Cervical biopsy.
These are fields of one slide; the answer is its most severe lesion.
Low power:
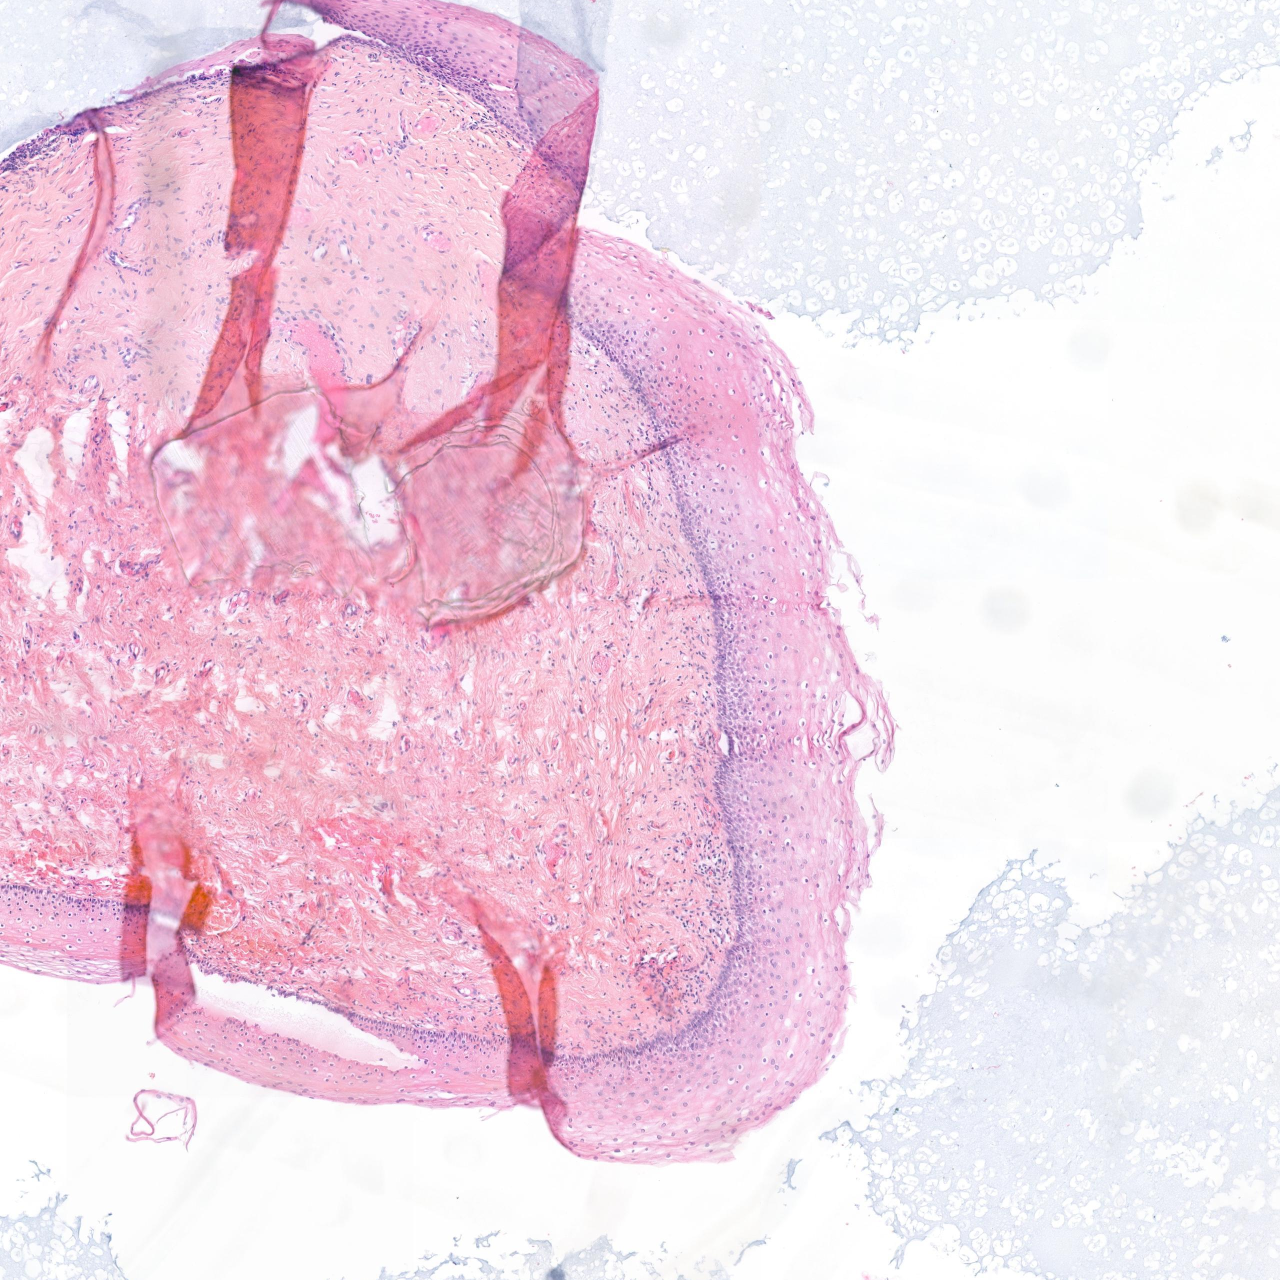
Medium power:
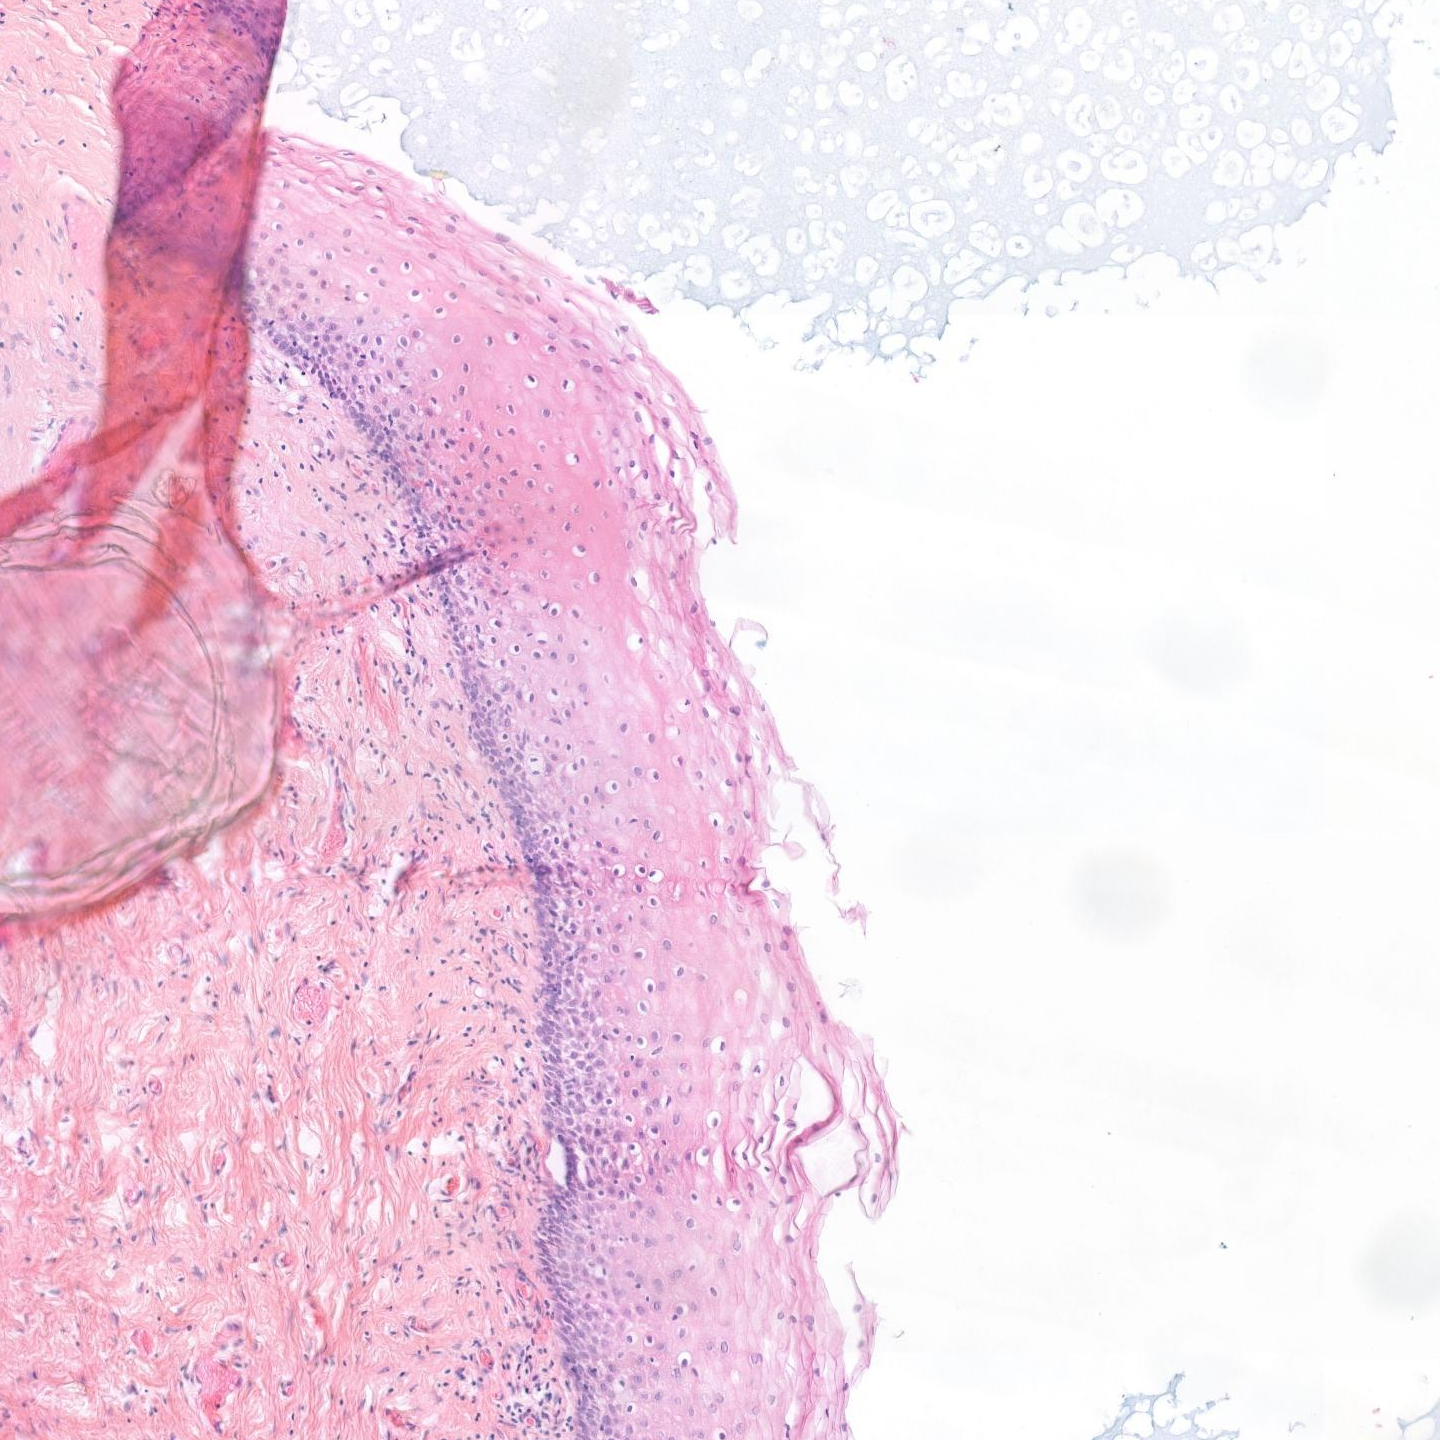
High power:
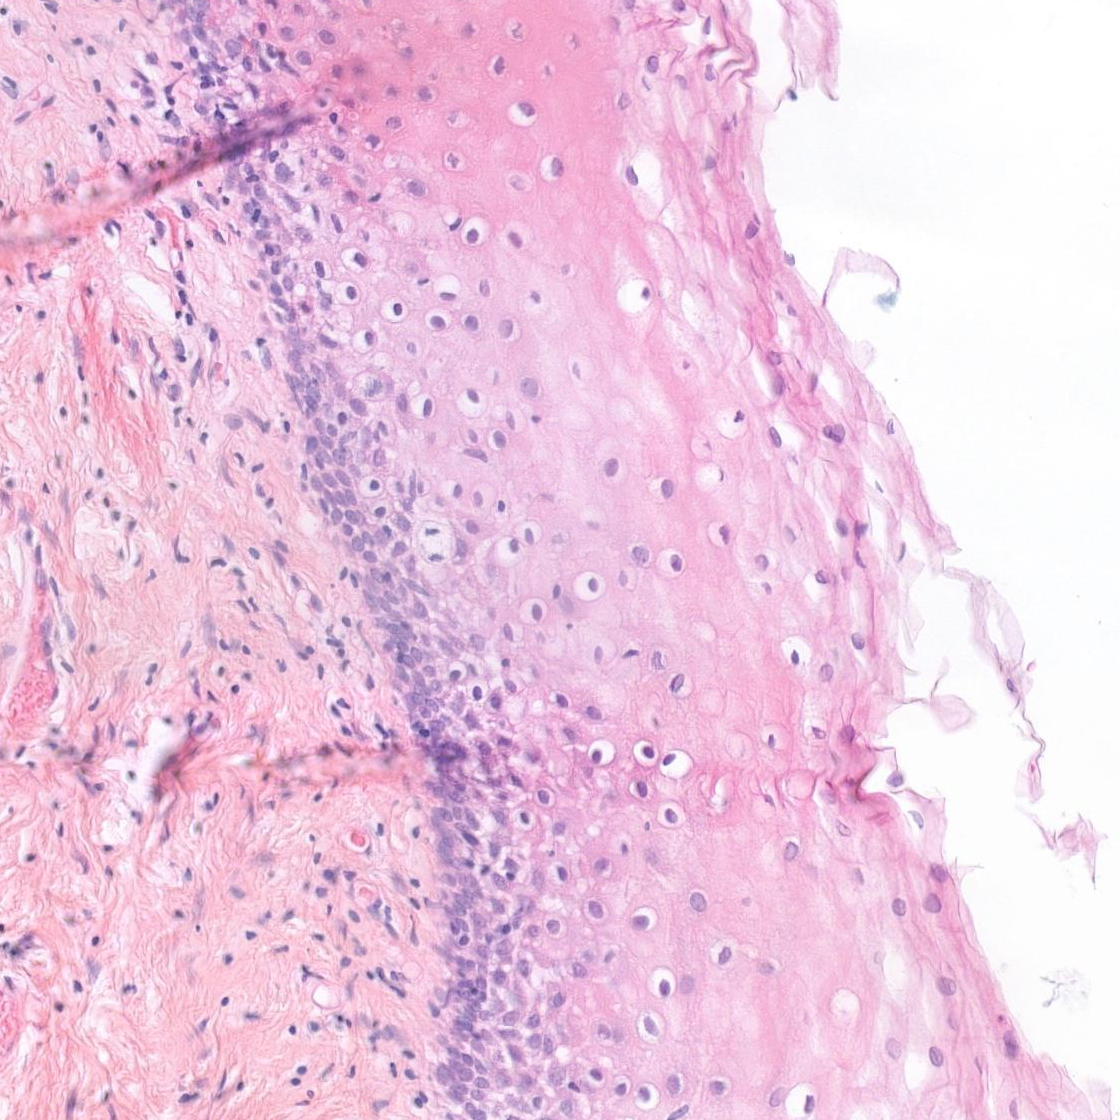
Benign (normal or subnormal).